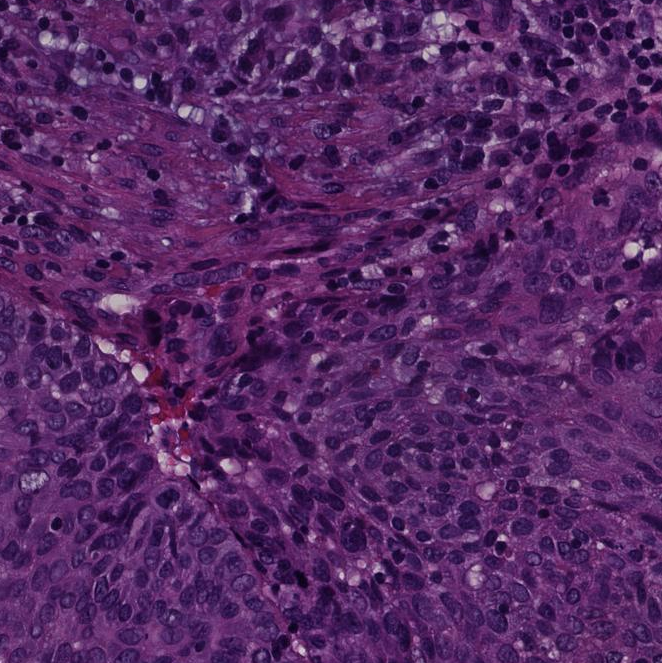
Biopsy of the uterine cervix.
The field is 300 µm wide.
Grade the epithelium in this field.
Invasive cancer (squamous carcinoma).